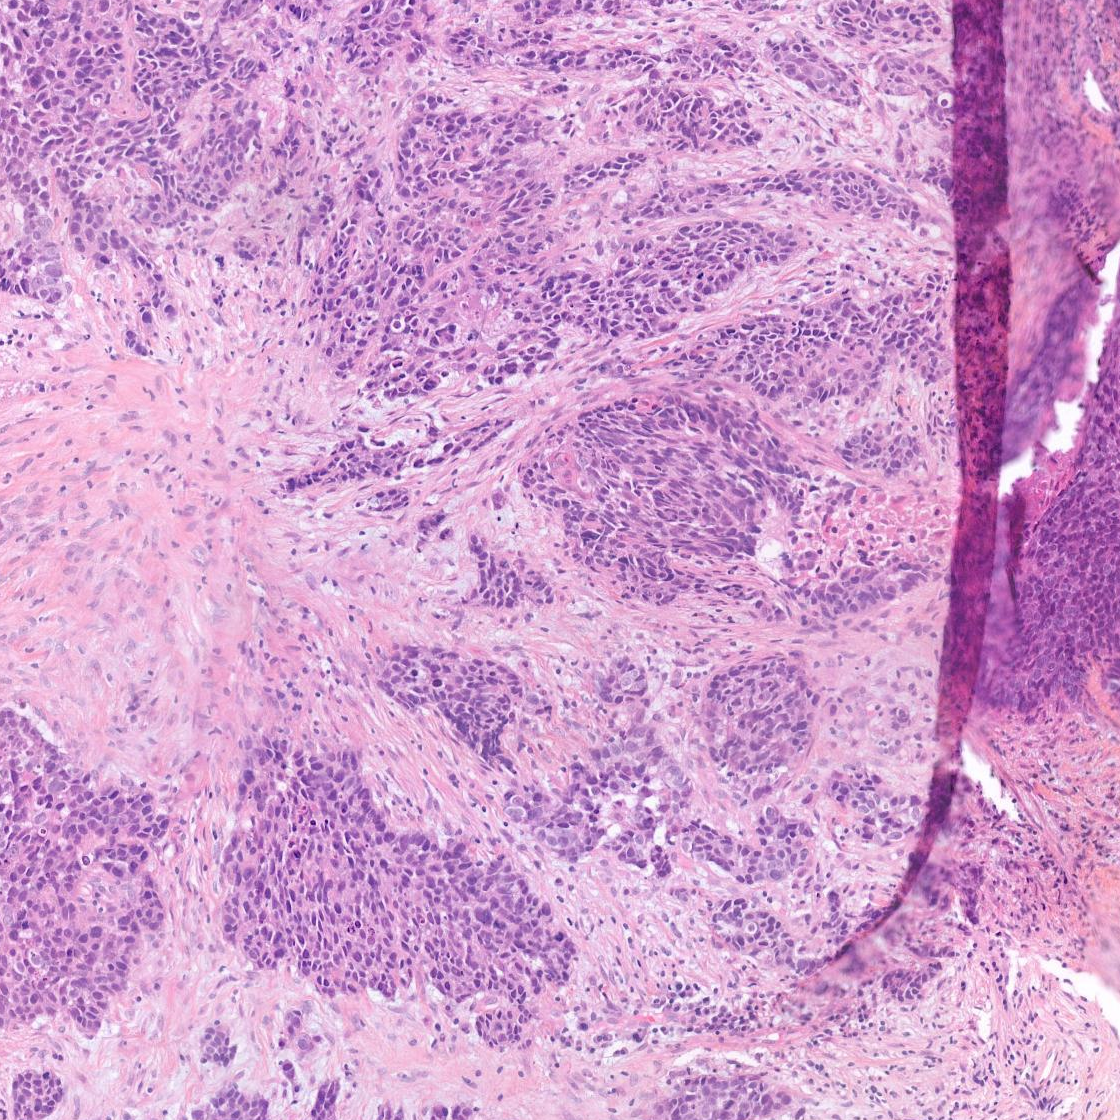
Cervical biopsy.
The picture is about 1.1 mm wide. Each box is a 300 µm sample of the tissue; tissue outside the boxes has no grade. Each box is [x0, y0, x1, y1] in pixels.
Invasive squamous carcinoma: [300, 60, 610, 369]; [516, 532, 826, 841]